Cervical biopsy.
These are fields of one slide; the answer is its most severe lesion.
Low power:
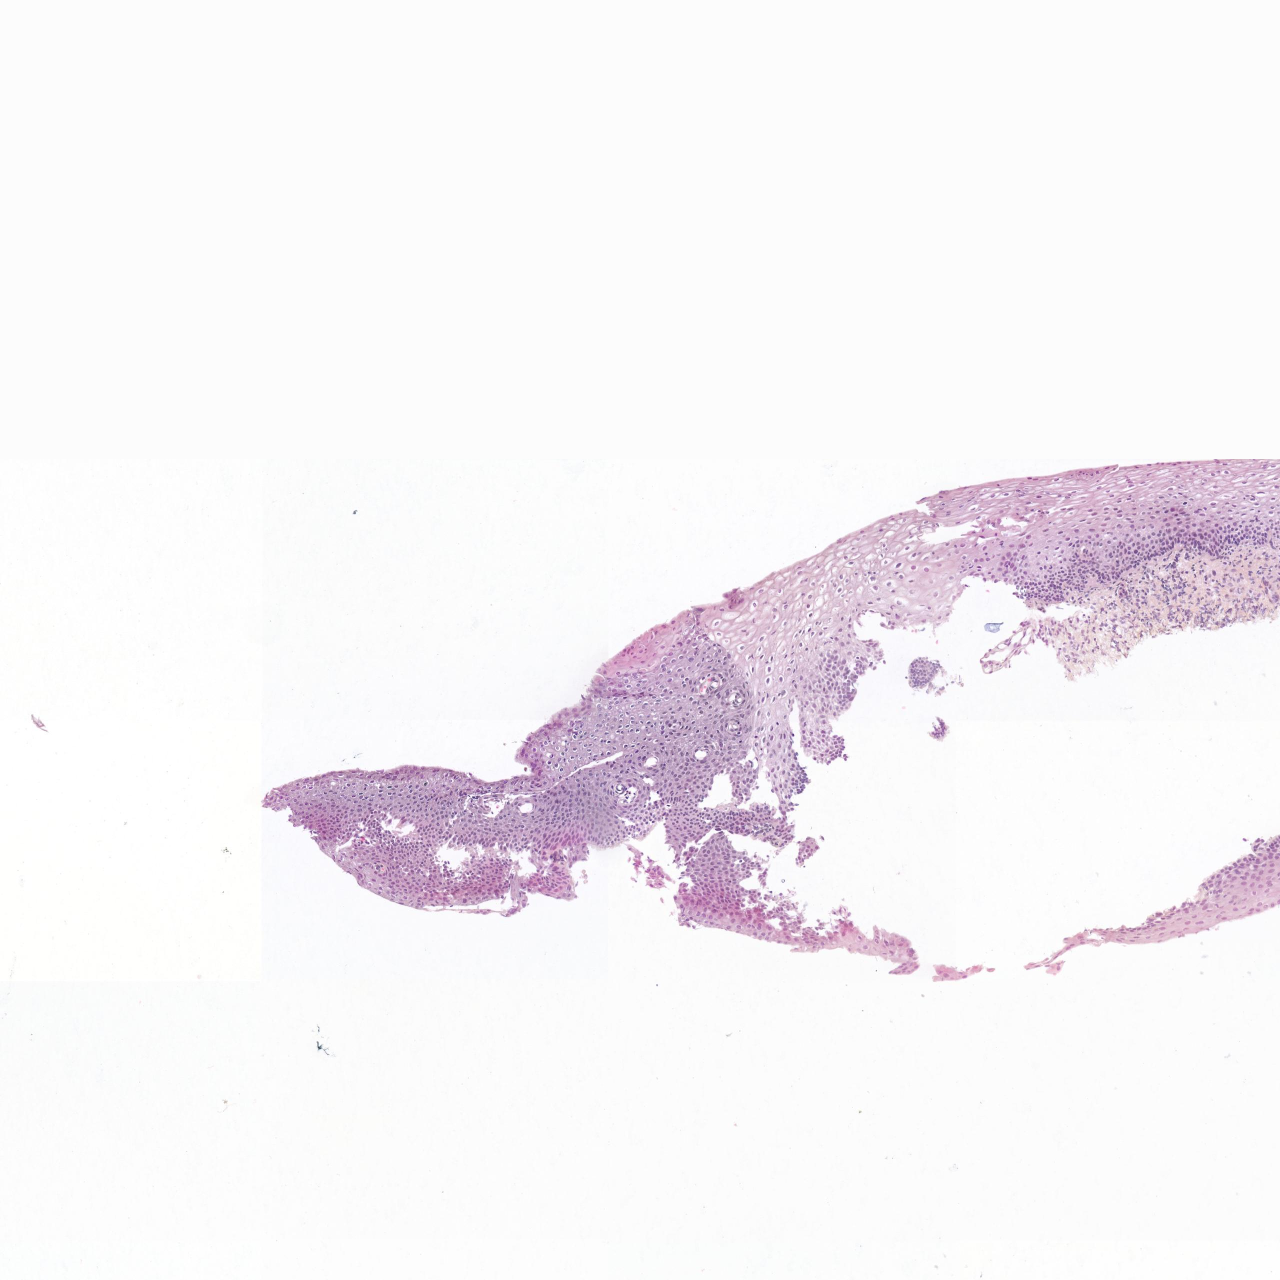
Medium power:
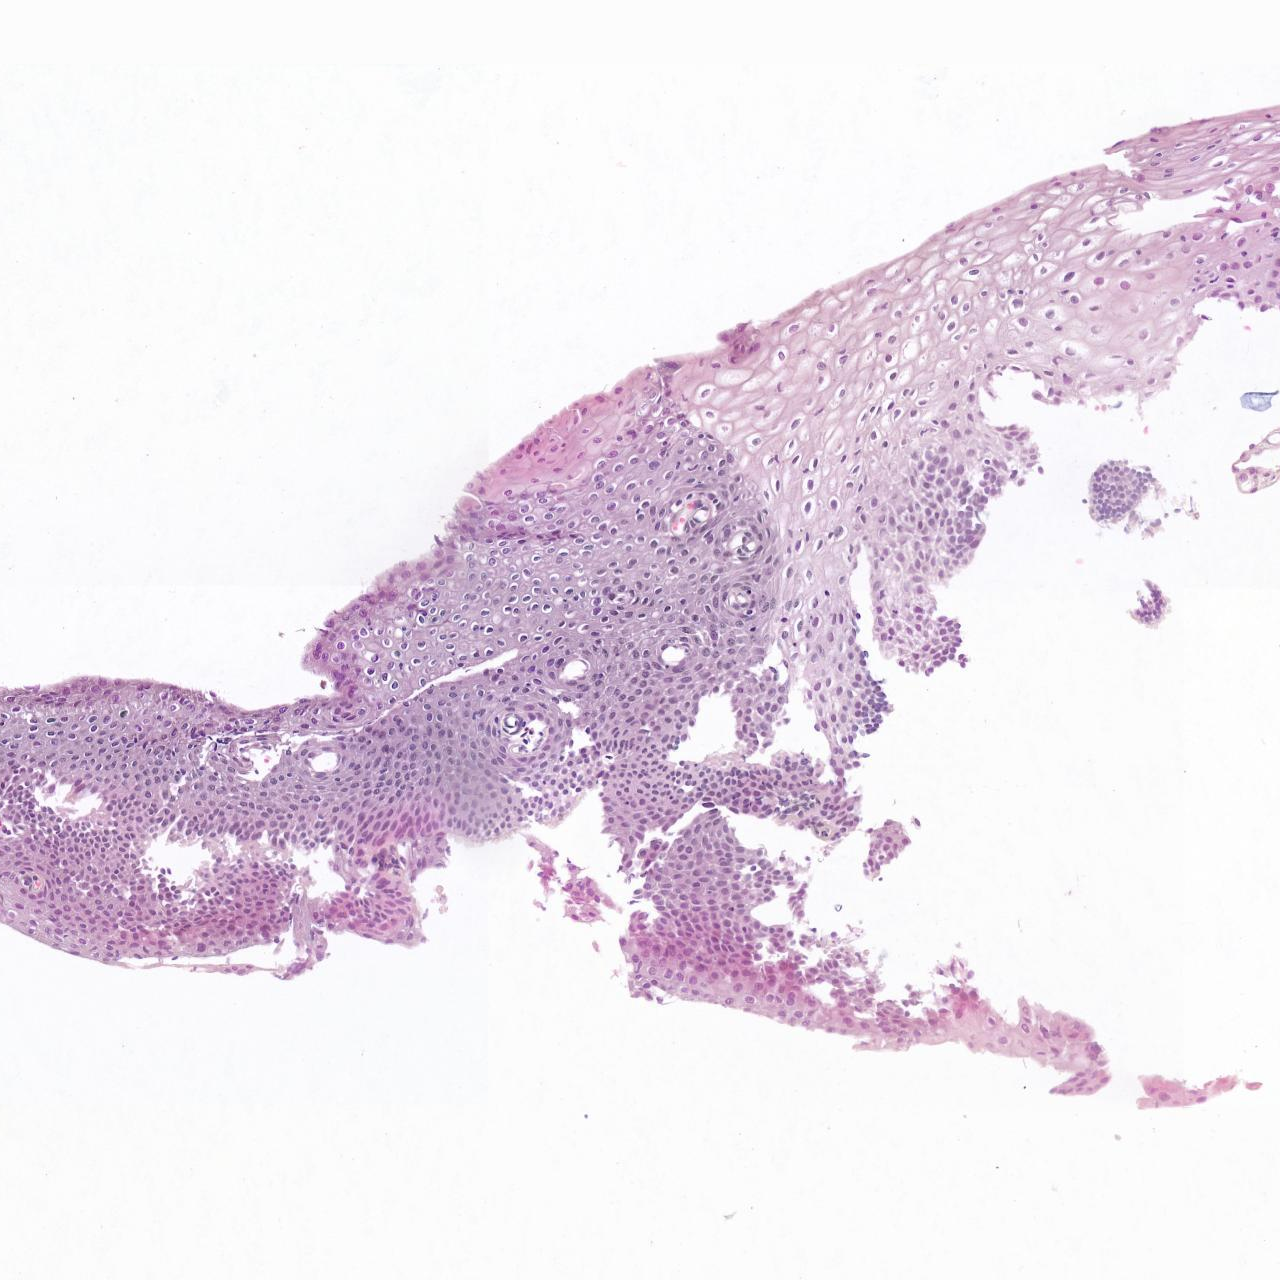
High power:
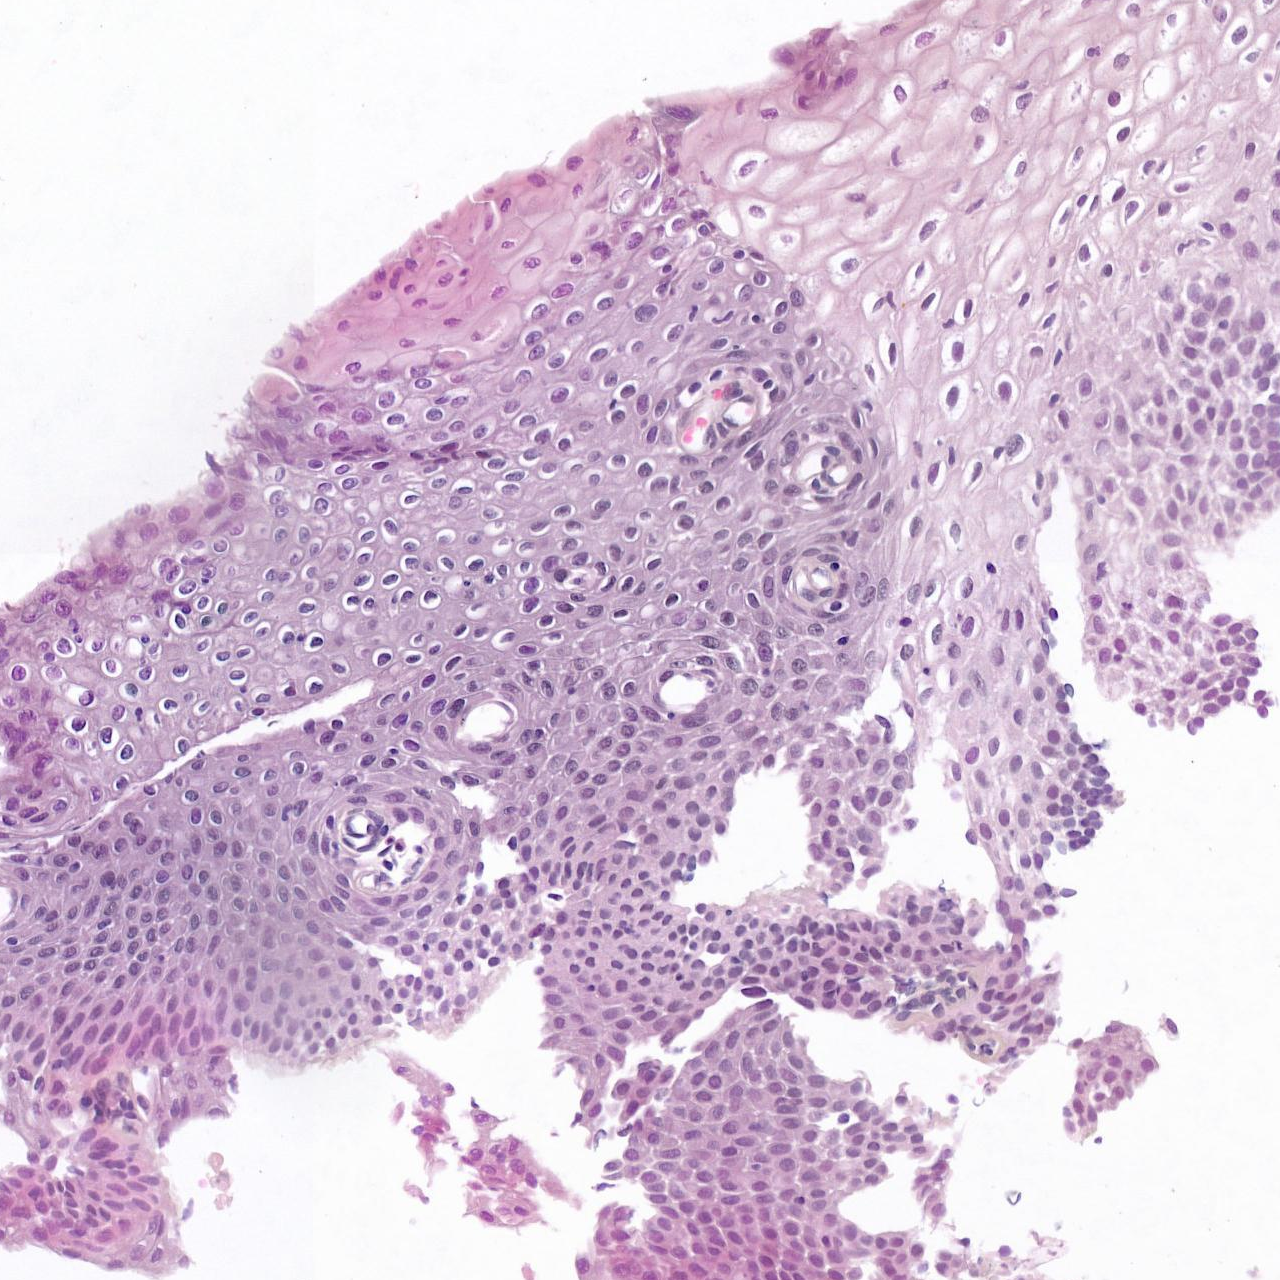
LSIL (low-grade squamous intraepithelial lesion).